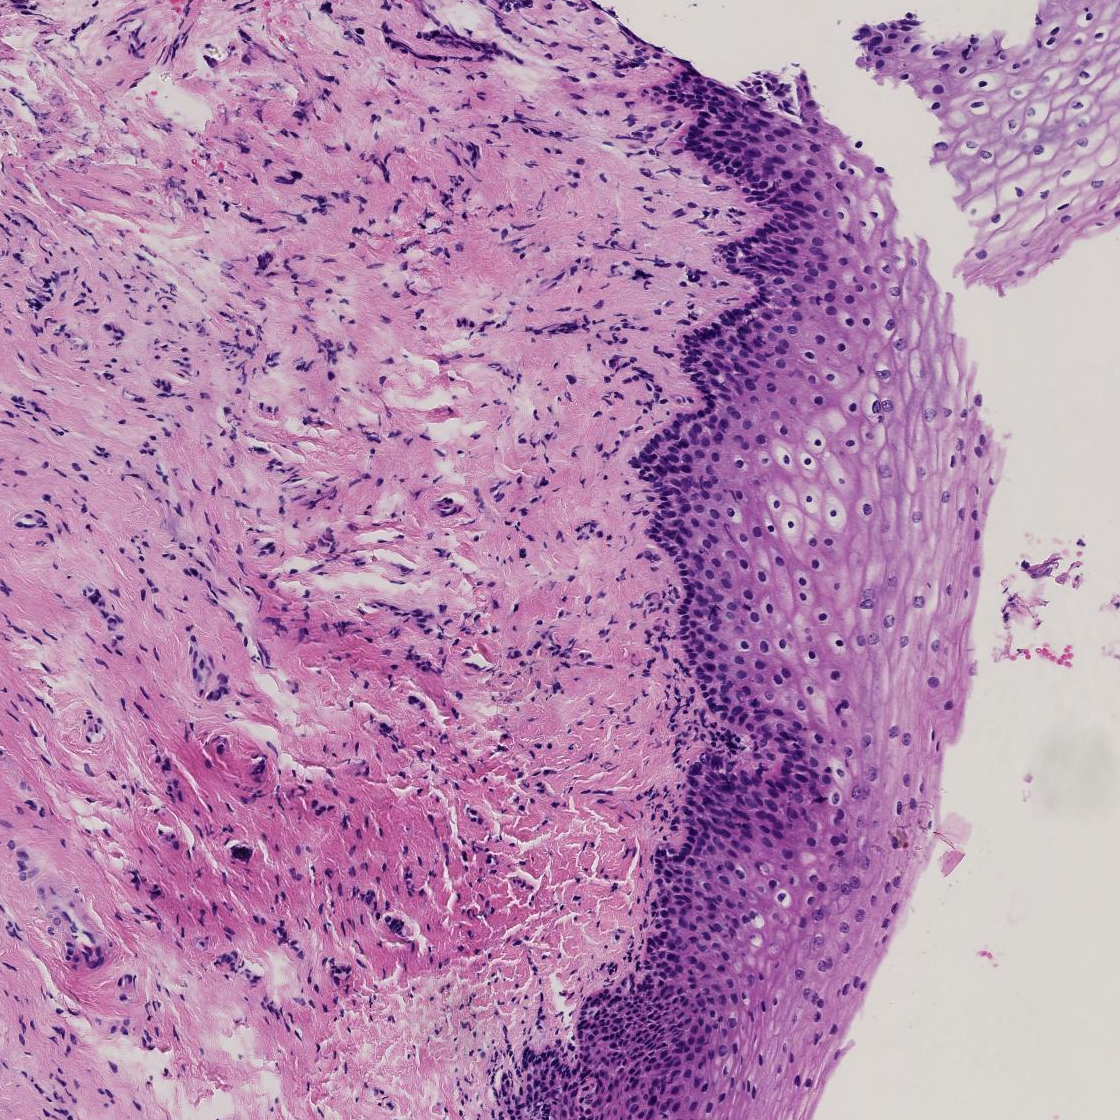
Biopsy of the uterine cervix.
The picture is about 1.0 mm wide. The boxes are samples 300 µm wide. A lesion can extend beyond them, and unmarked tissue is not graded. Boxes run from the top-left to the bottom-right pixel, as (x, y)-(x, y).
Benign: (519, 442)-(850, 774)